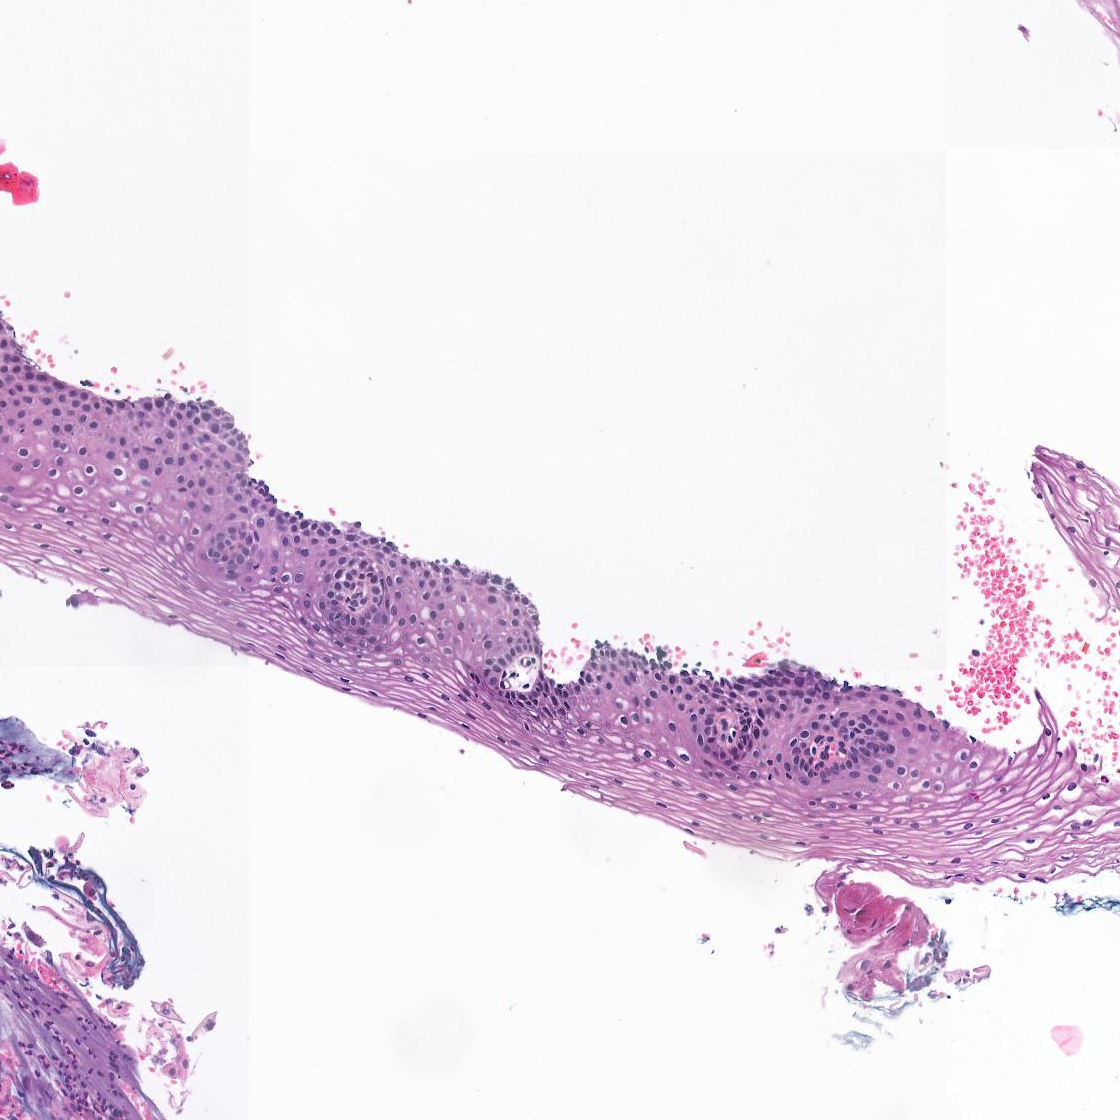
Biopsy of the uterine cervix.
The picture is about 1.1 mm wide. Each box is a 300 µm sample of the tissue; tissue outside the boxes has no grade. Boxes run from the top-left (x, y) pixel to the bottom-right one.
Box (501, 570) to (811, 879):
Benign.
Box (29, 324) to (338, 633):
Benign.